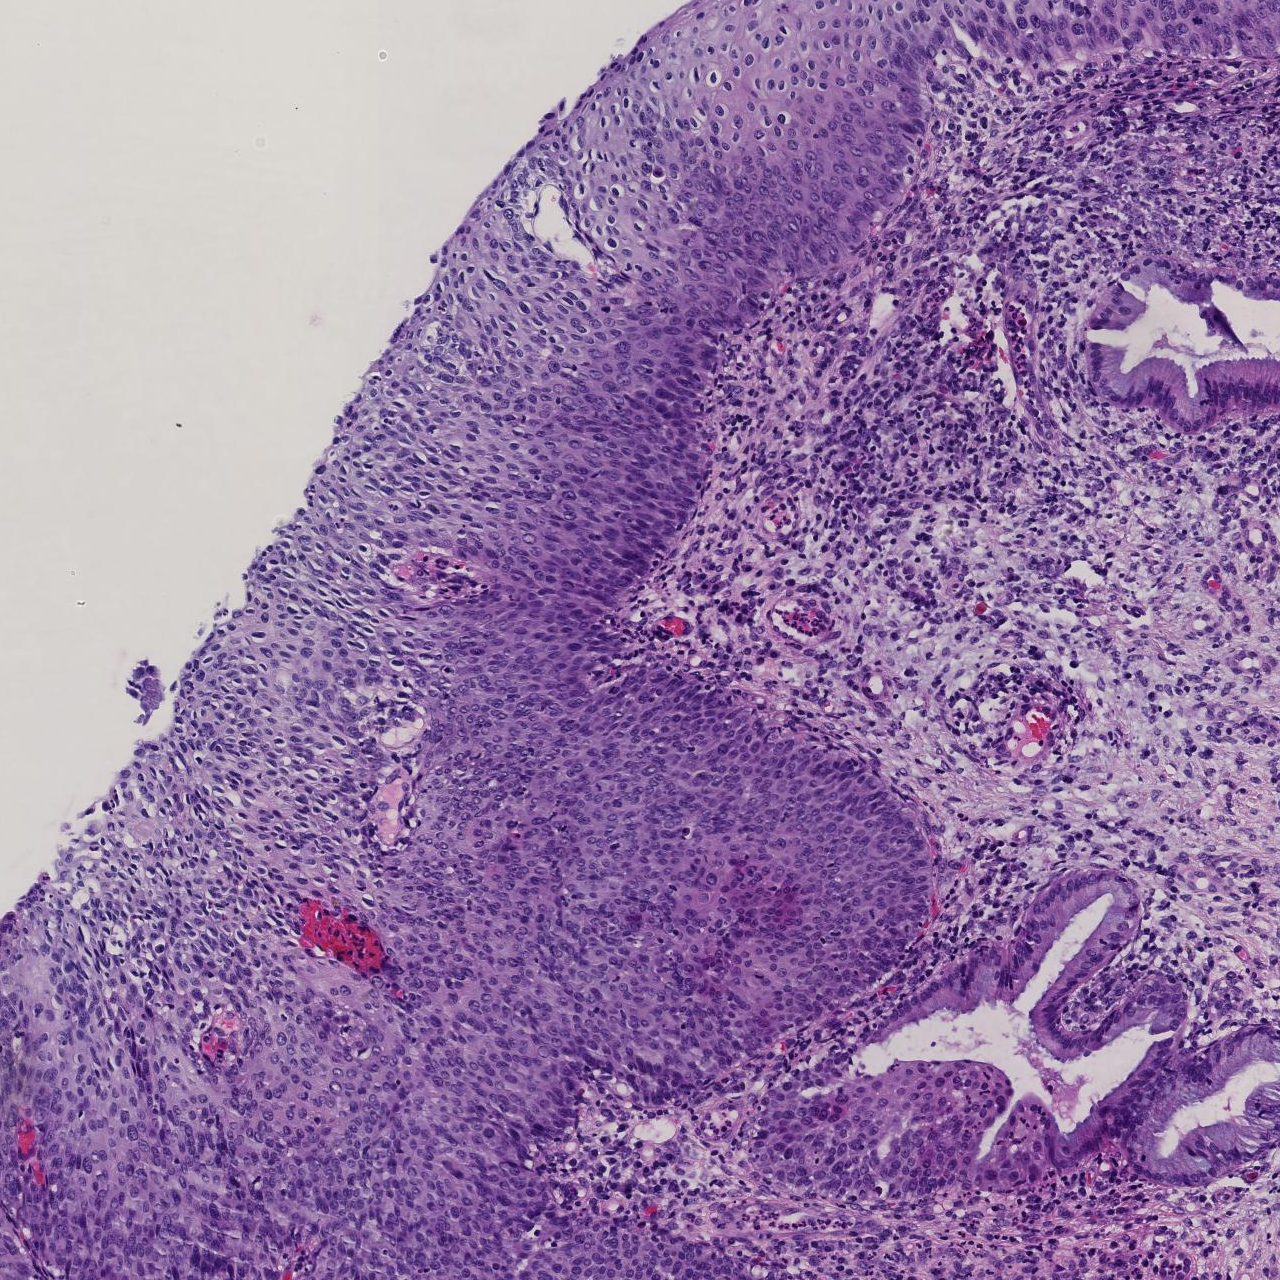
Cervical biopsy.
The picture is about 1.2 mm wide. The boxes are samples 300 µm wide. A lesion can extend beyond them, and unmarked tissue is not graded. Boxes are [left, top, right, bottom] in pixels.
HSIL (high-grade squamous intraepithelial lesion): [601, 560, 933, 891]